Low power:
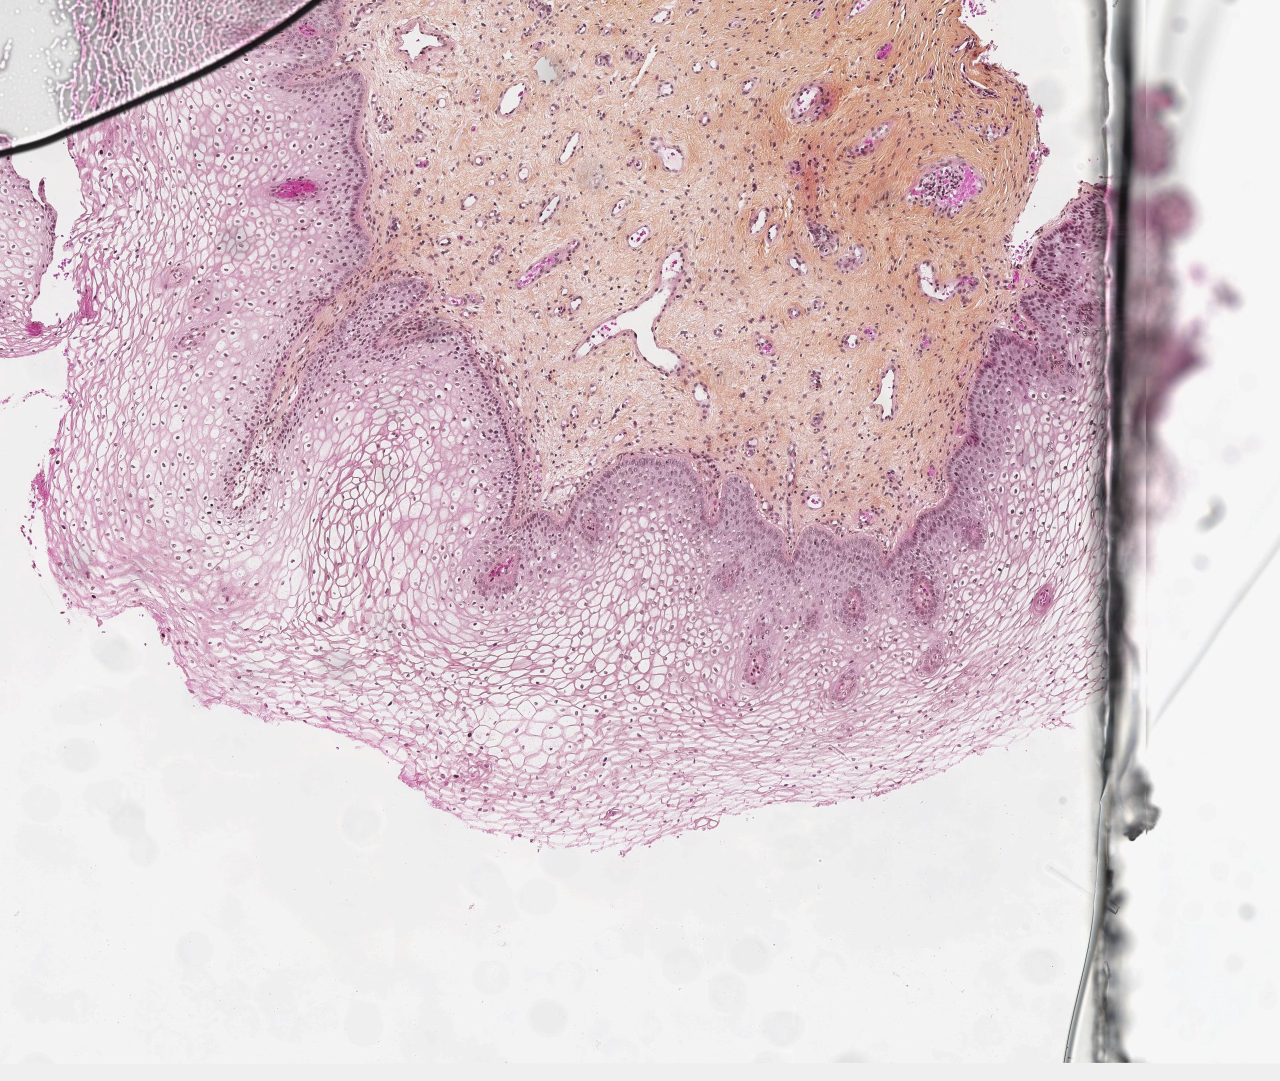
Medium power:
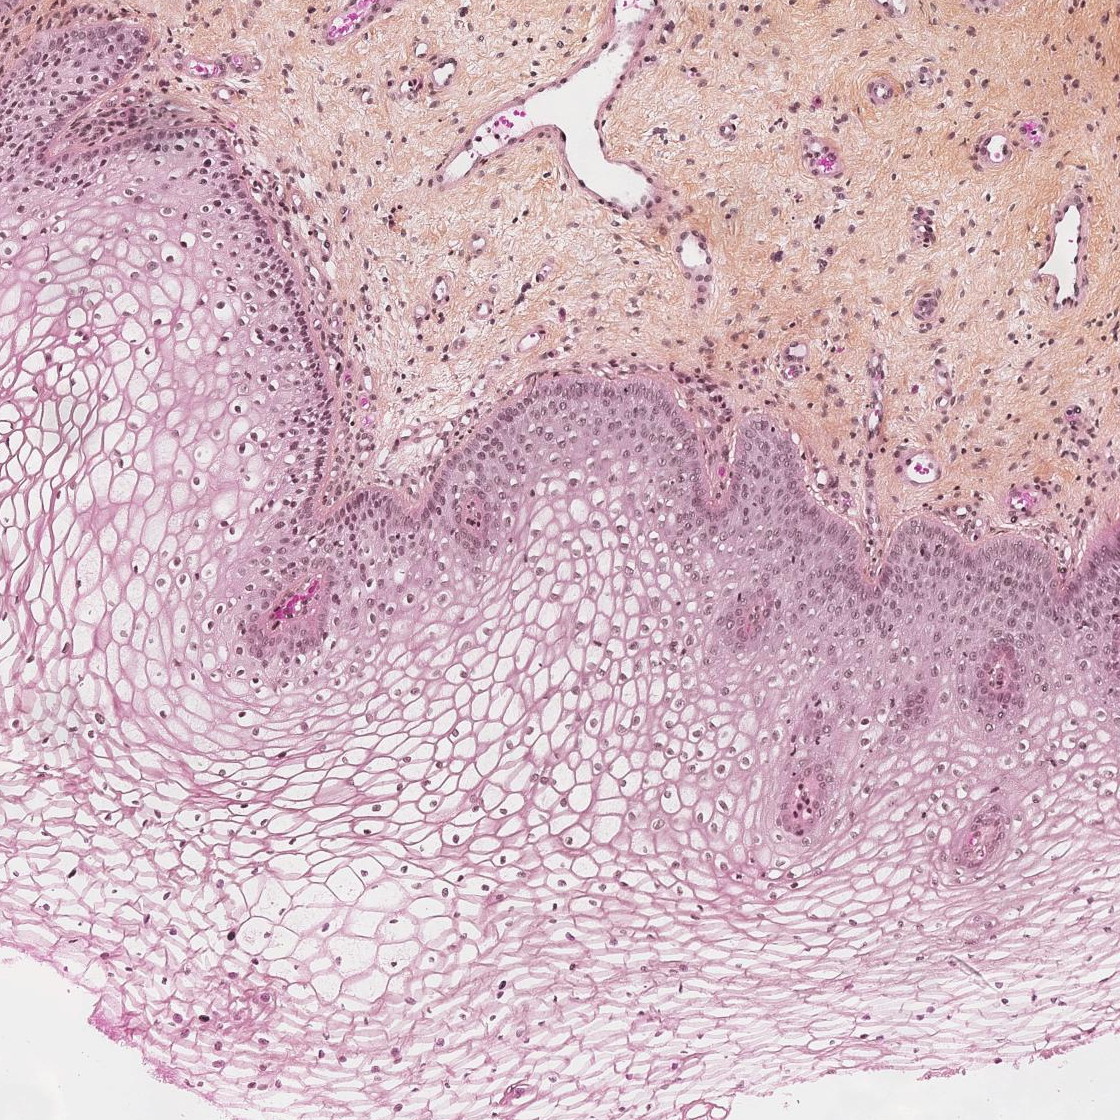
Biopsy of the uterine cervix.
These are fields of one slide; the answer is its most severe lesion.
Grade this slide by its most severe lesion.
Slide grade: benign (normal or subnormal).